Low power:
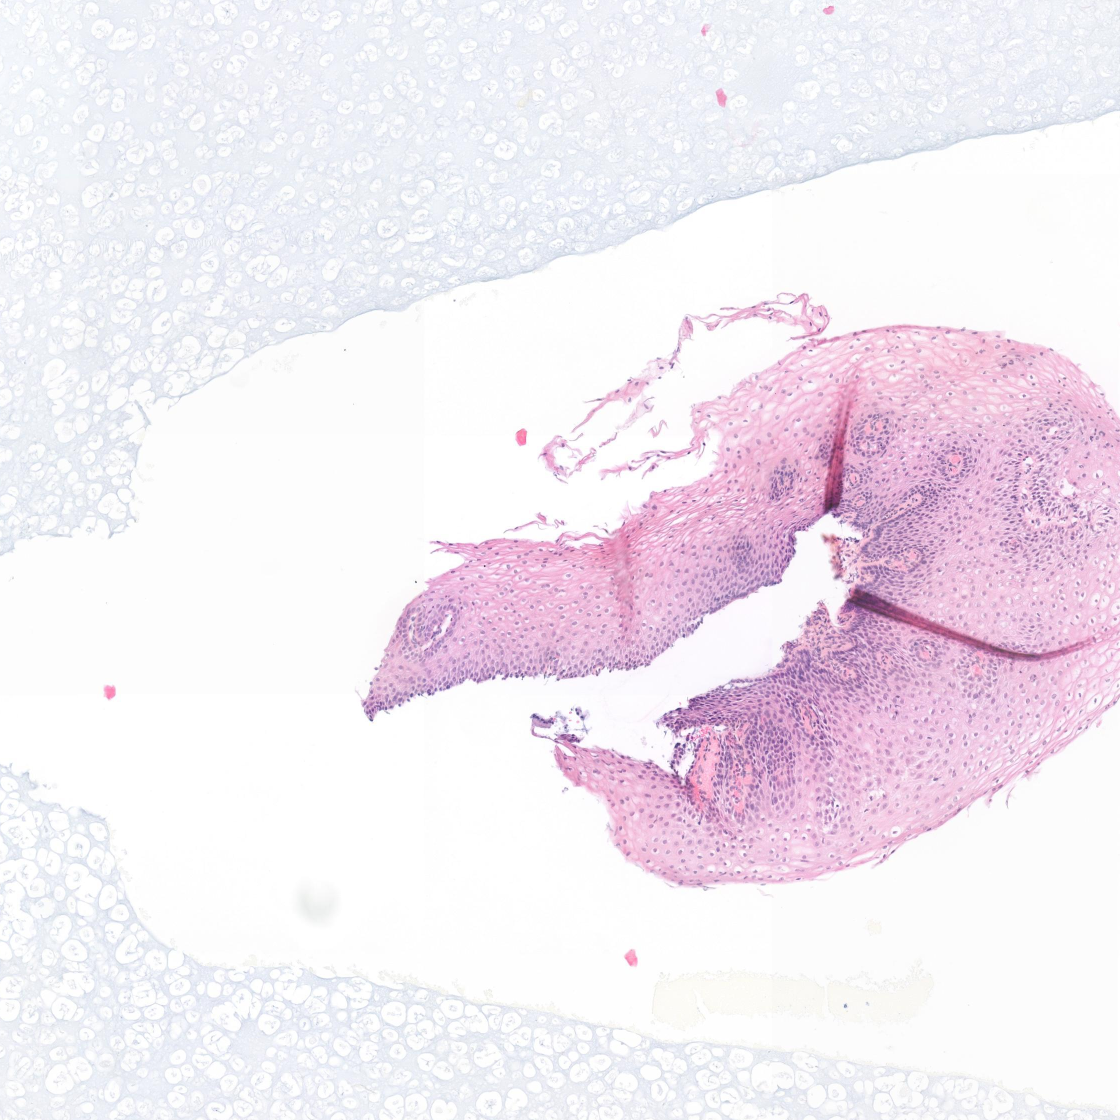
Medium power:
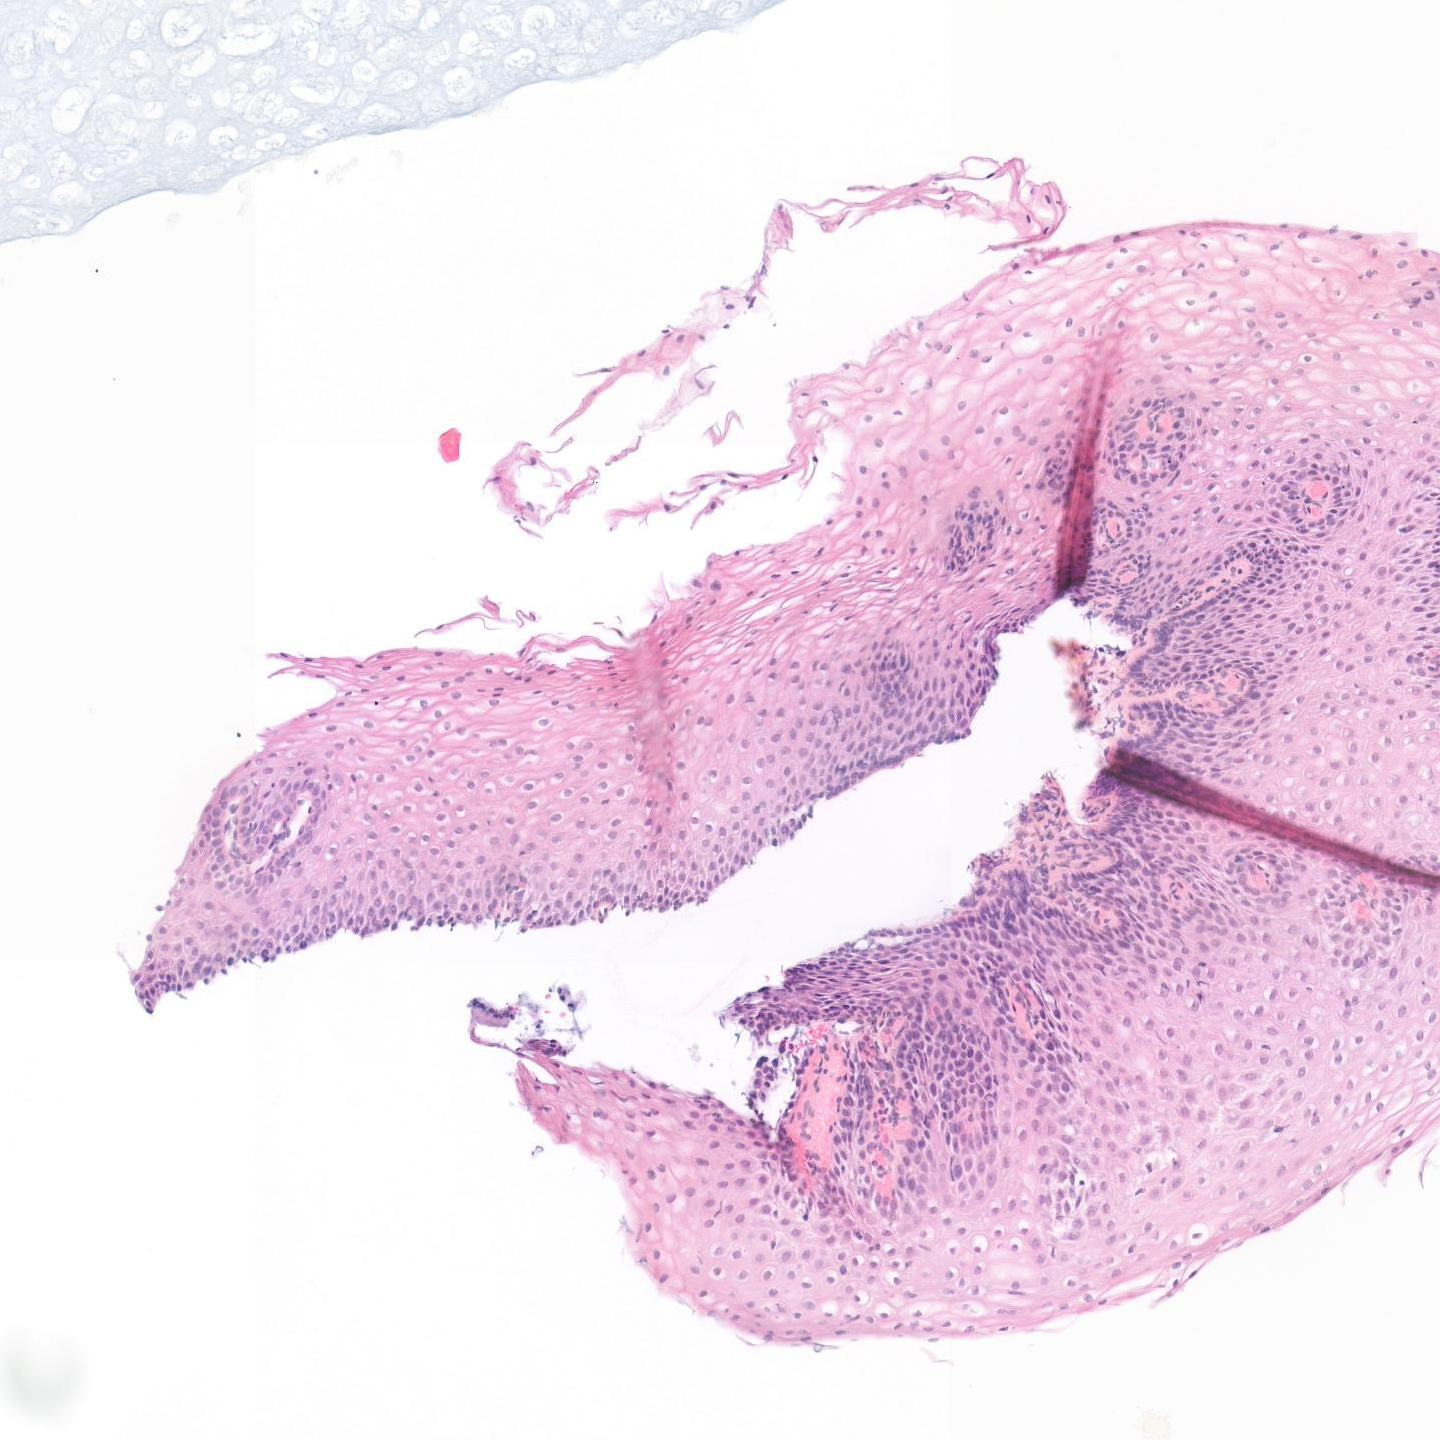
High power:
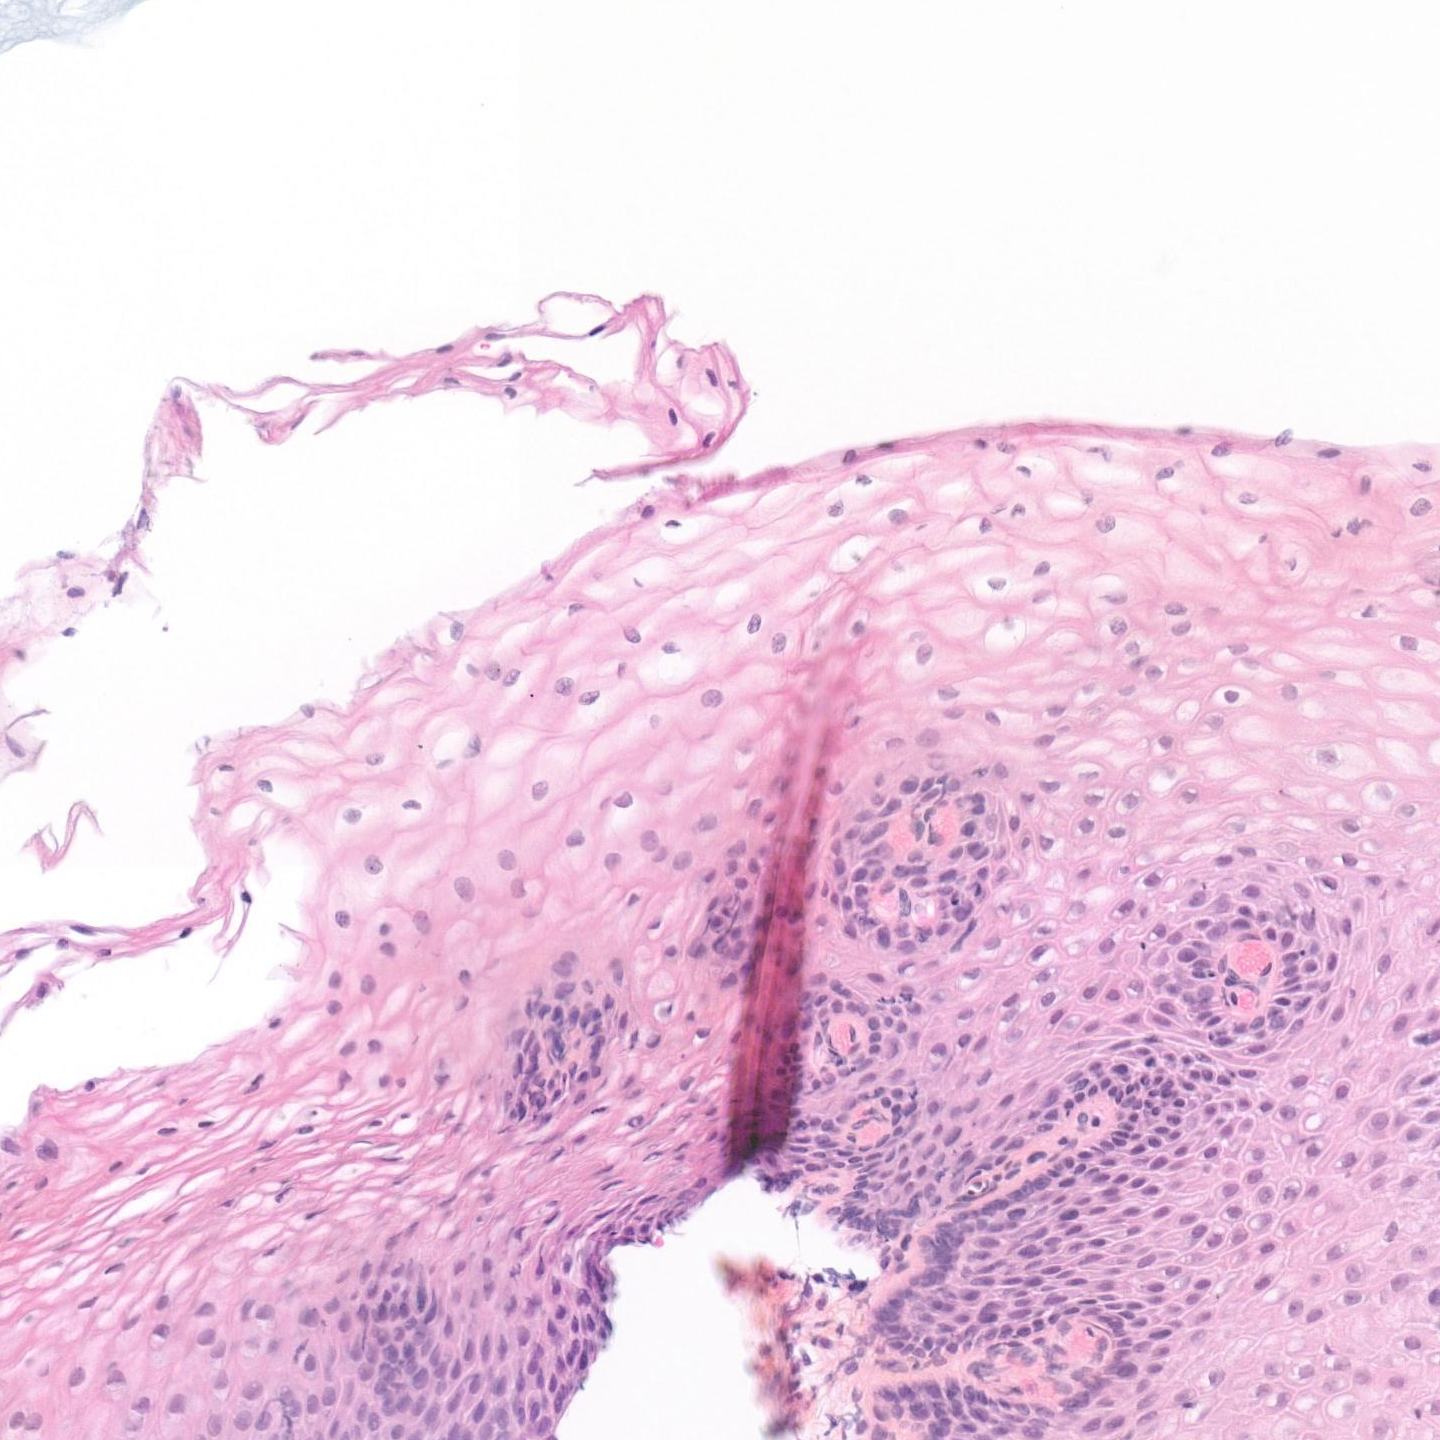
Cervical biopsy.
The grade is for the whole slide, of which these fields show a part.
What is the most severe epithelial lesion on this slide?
Slide grade: benign.